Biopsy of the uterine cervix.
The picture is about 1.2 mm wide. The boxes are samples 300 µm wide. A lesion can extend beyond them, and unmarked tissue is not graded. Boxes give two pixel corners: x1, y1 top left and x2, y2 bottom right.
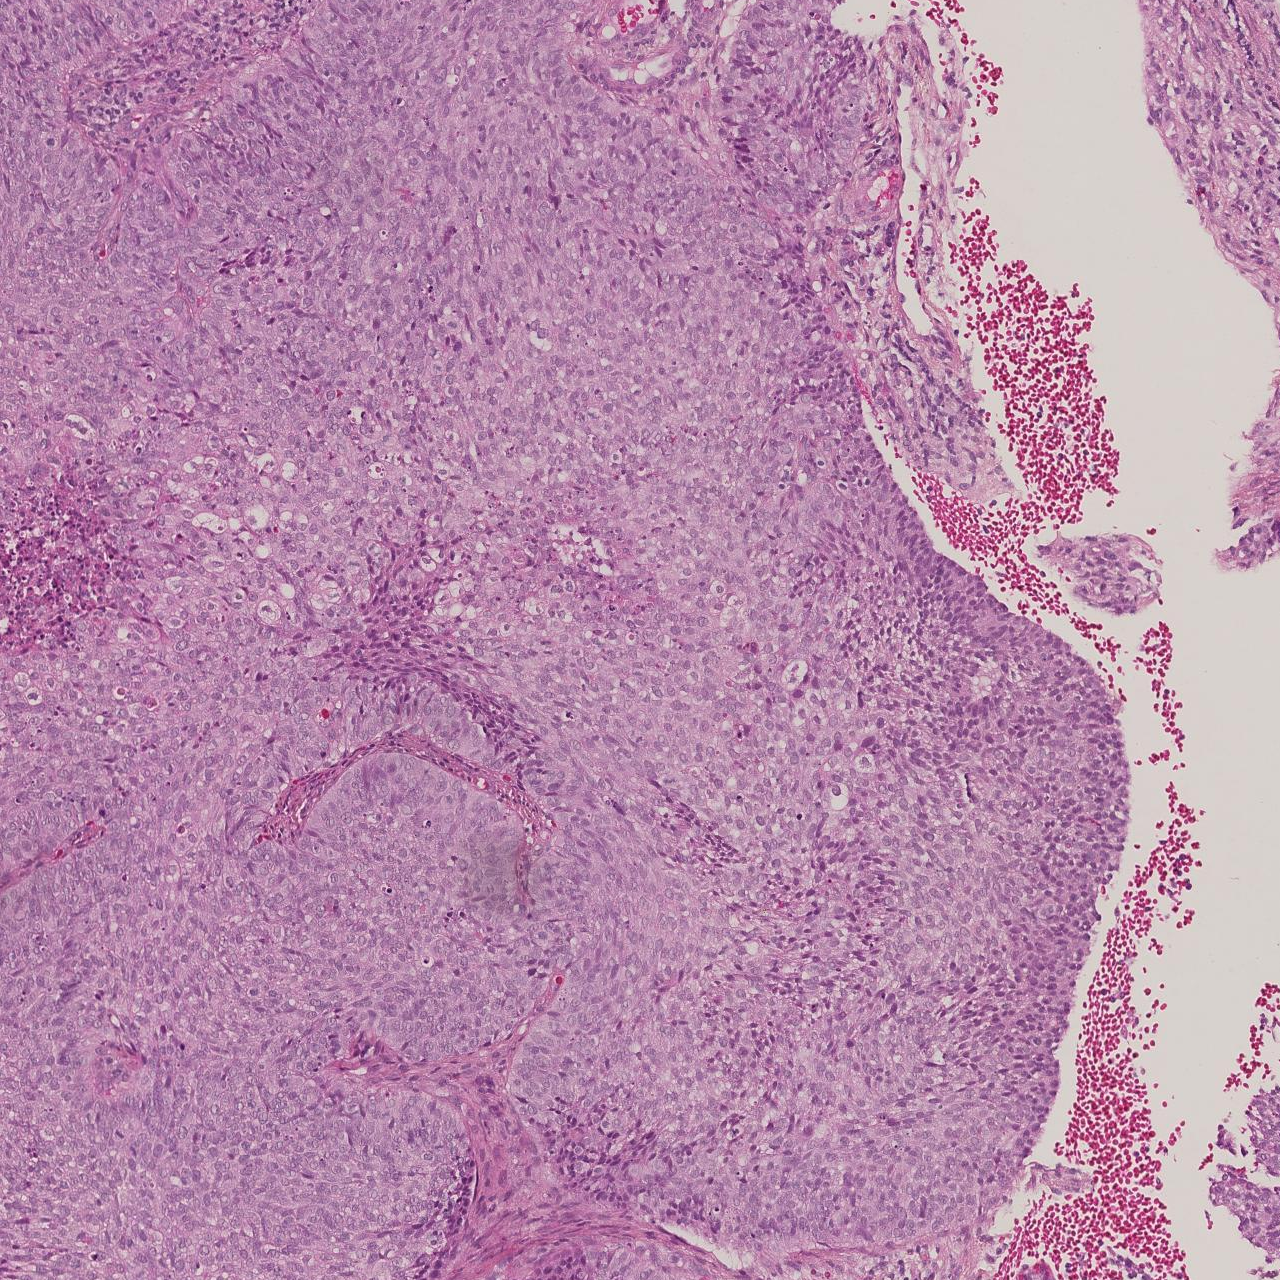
Invasive cancer (squamous carcinoma): x1=625 y1=756 x2=957 y2=1088